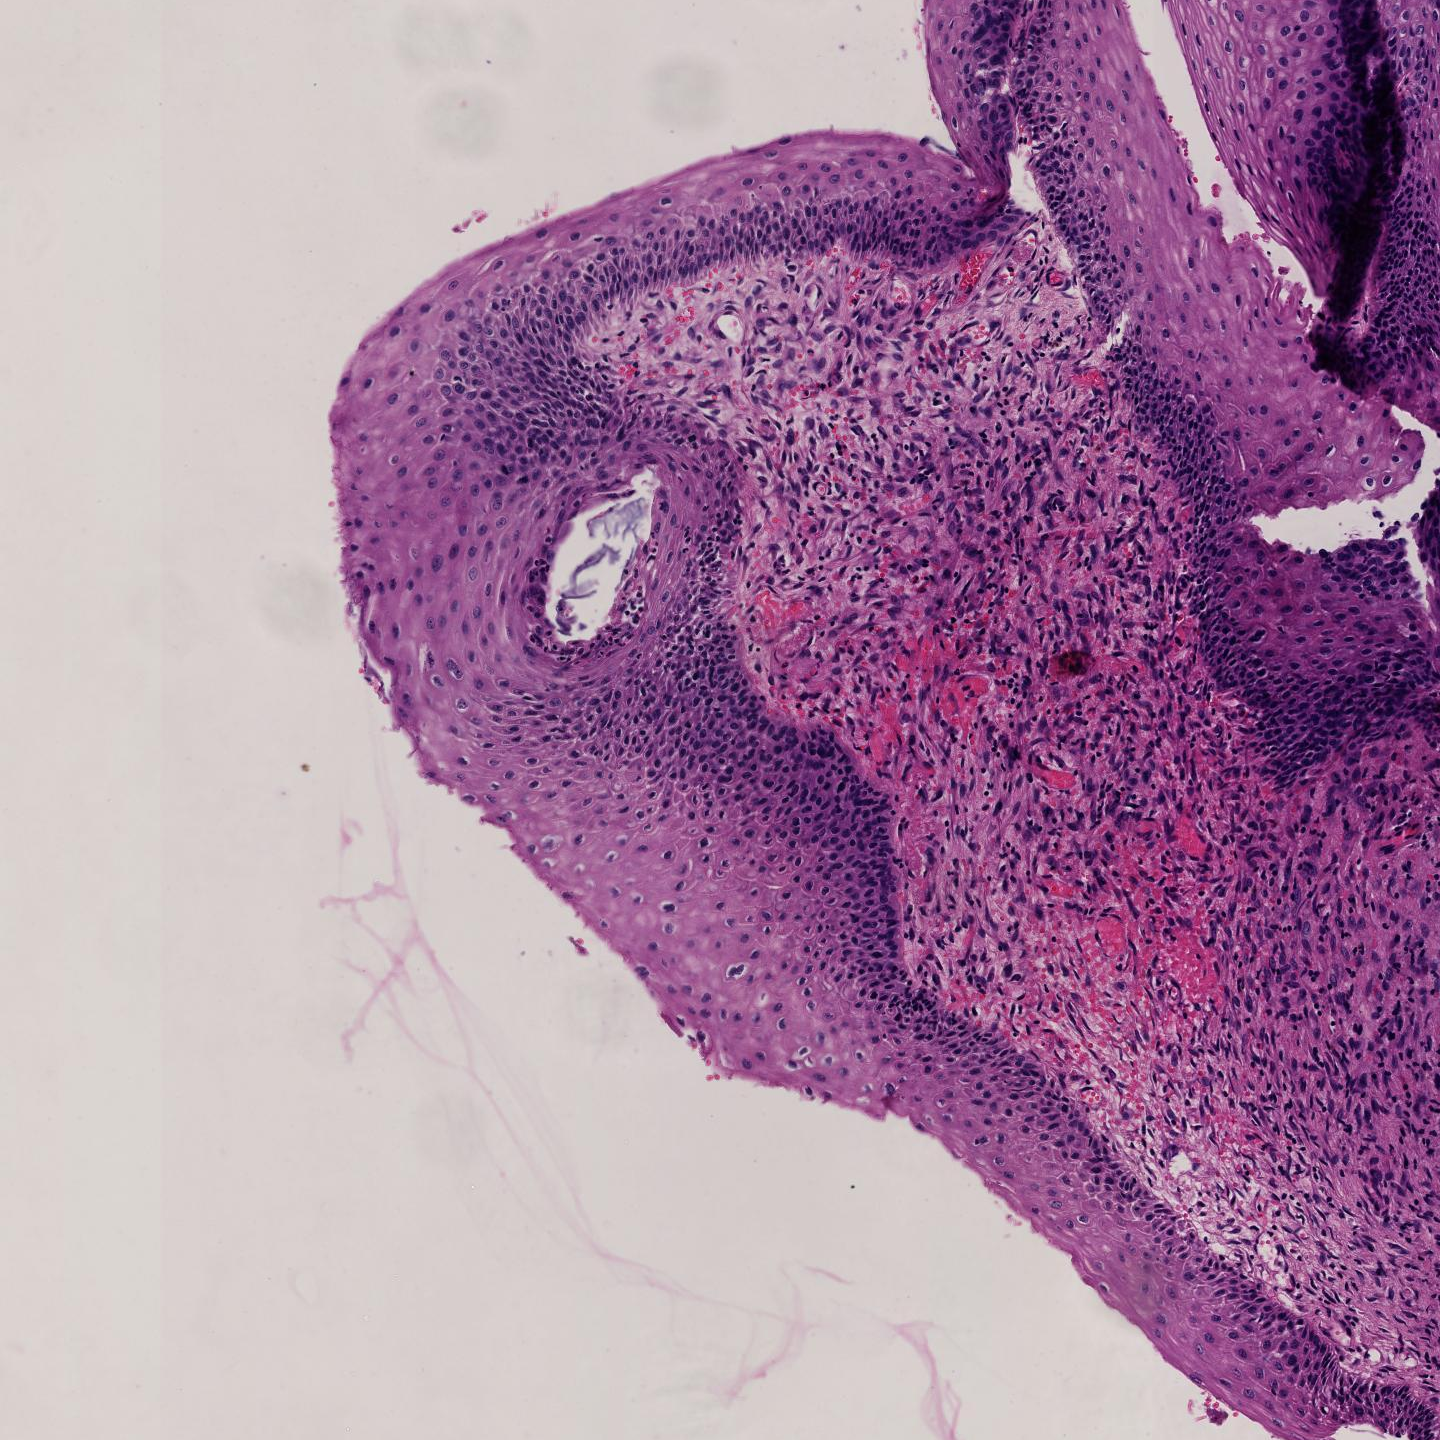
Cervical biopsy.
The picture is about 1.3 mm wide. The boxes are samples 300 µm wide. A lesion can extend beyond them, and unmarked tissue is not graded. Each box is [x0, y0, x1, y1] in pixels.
Low-grade squamous intraepithelial lesion: [702, 646, 1033, 978]